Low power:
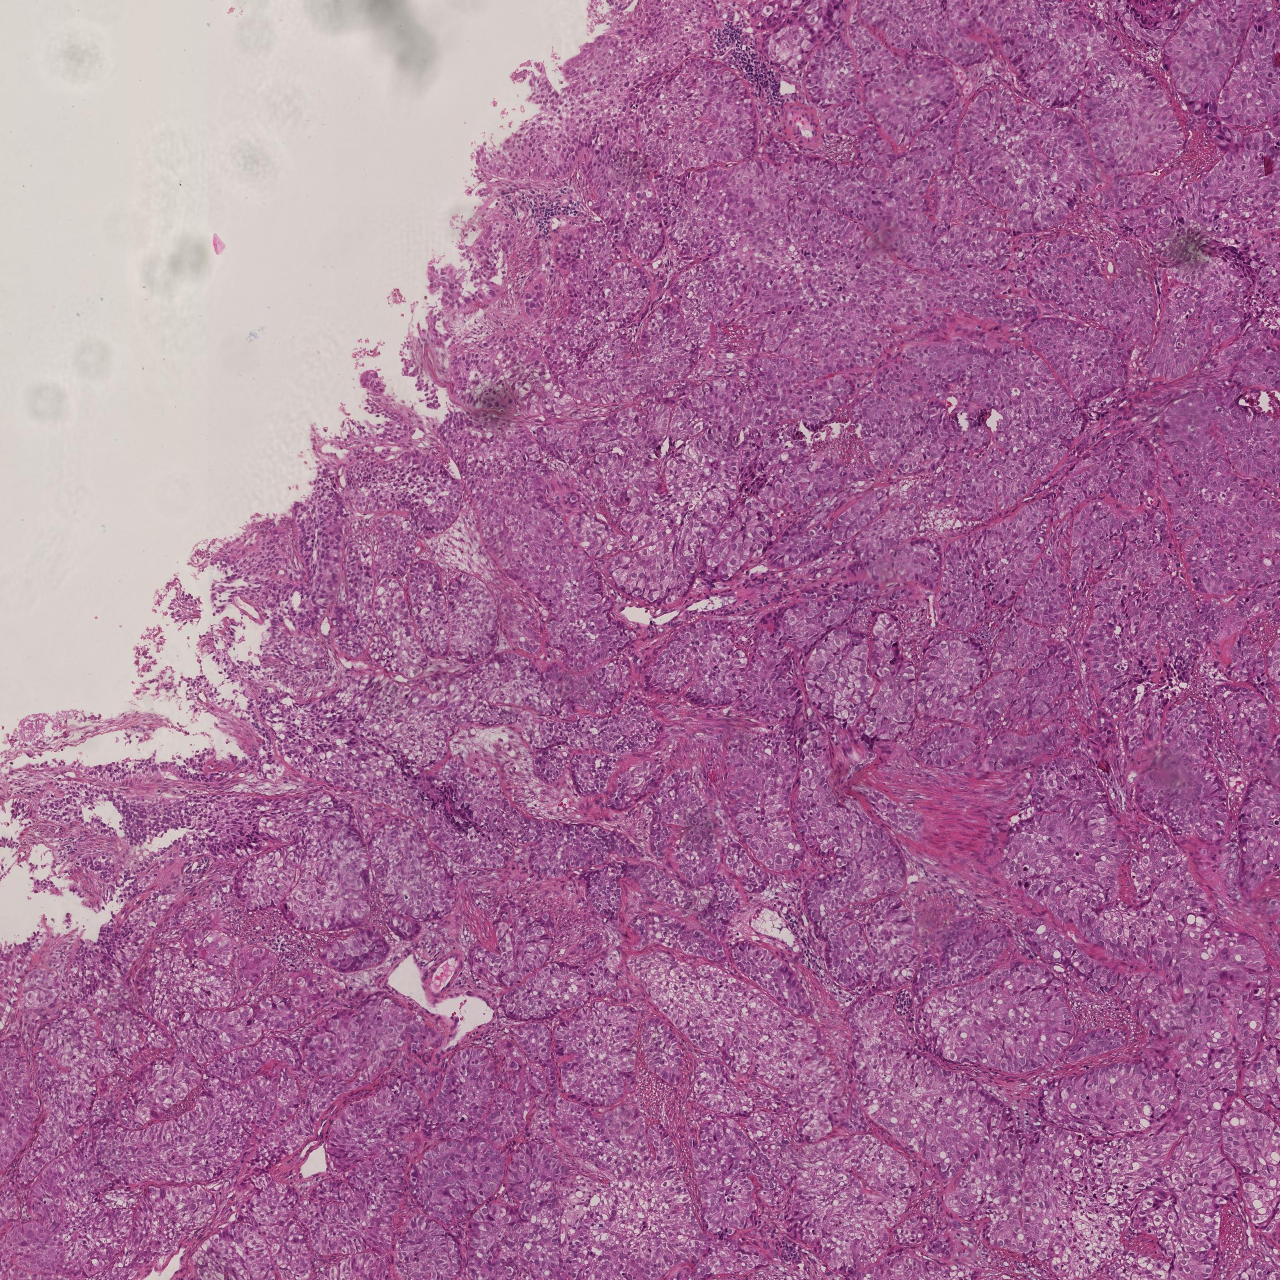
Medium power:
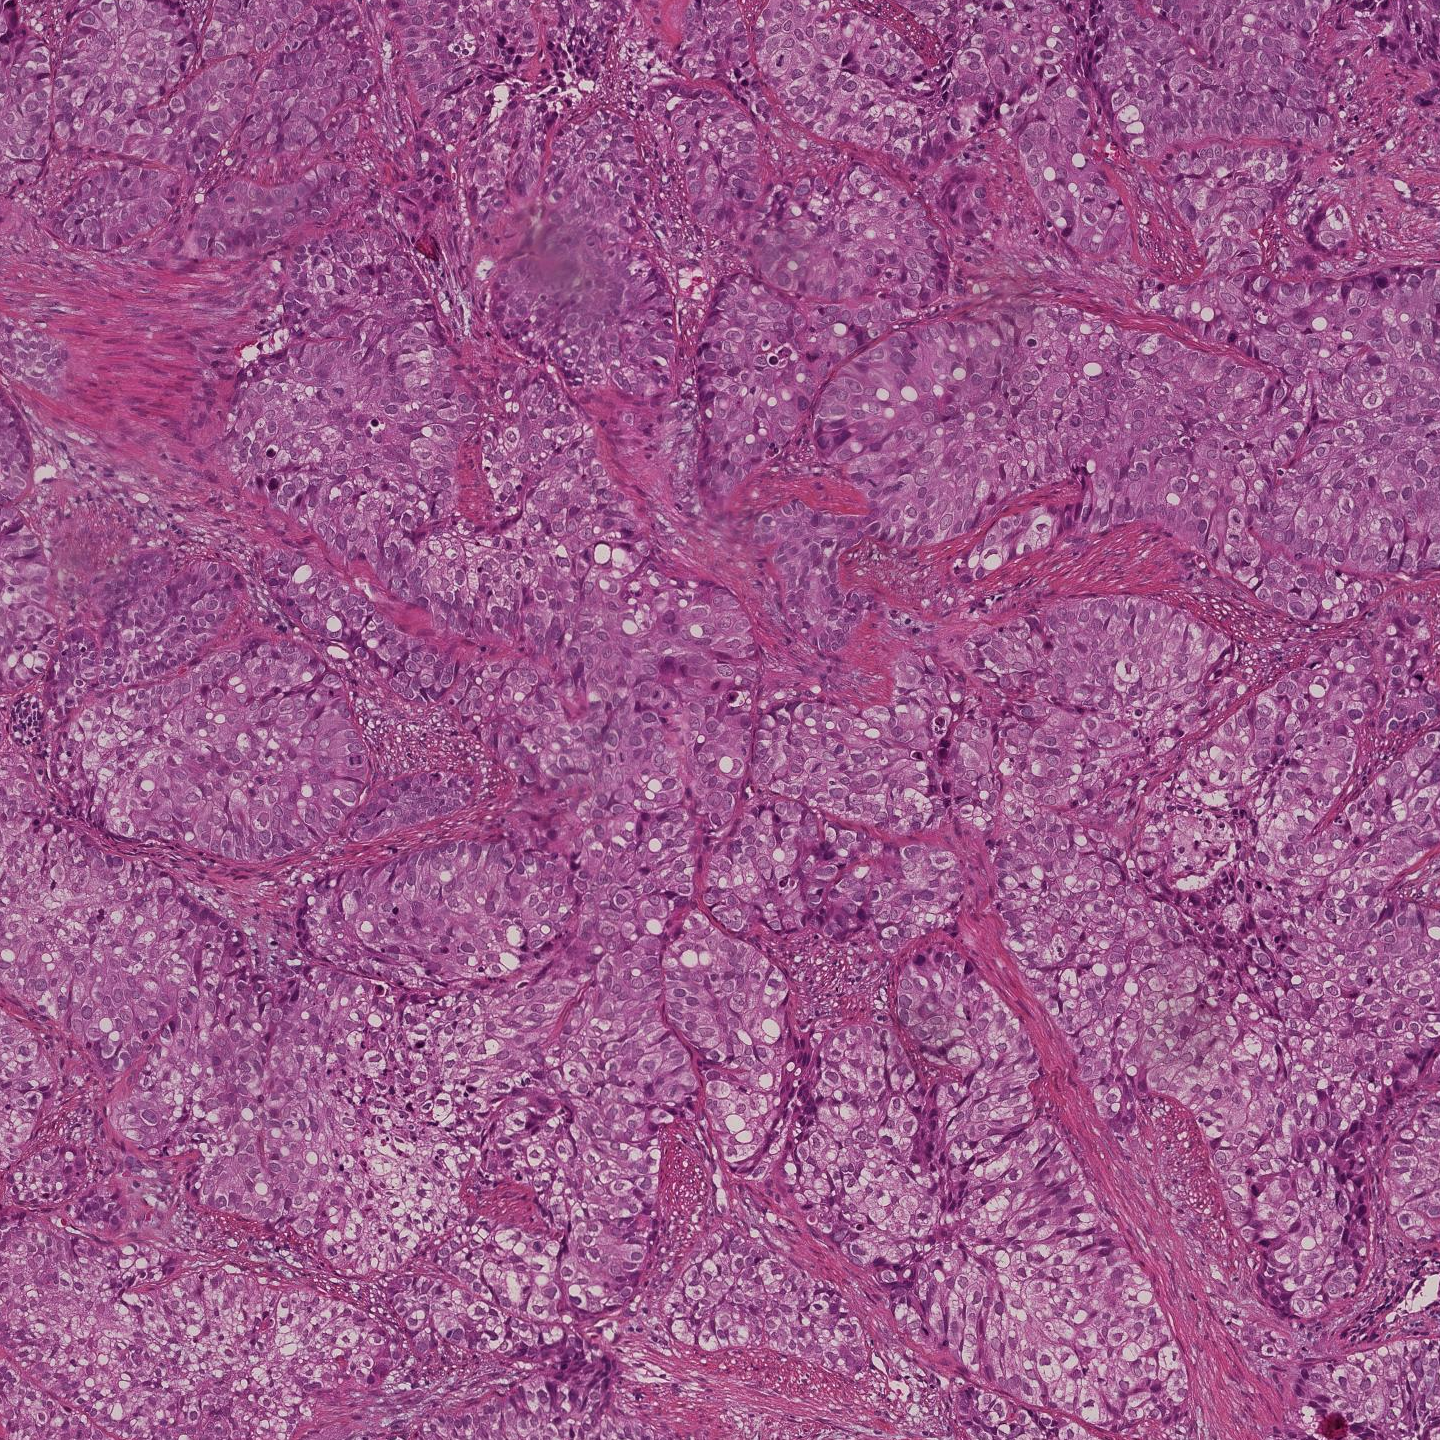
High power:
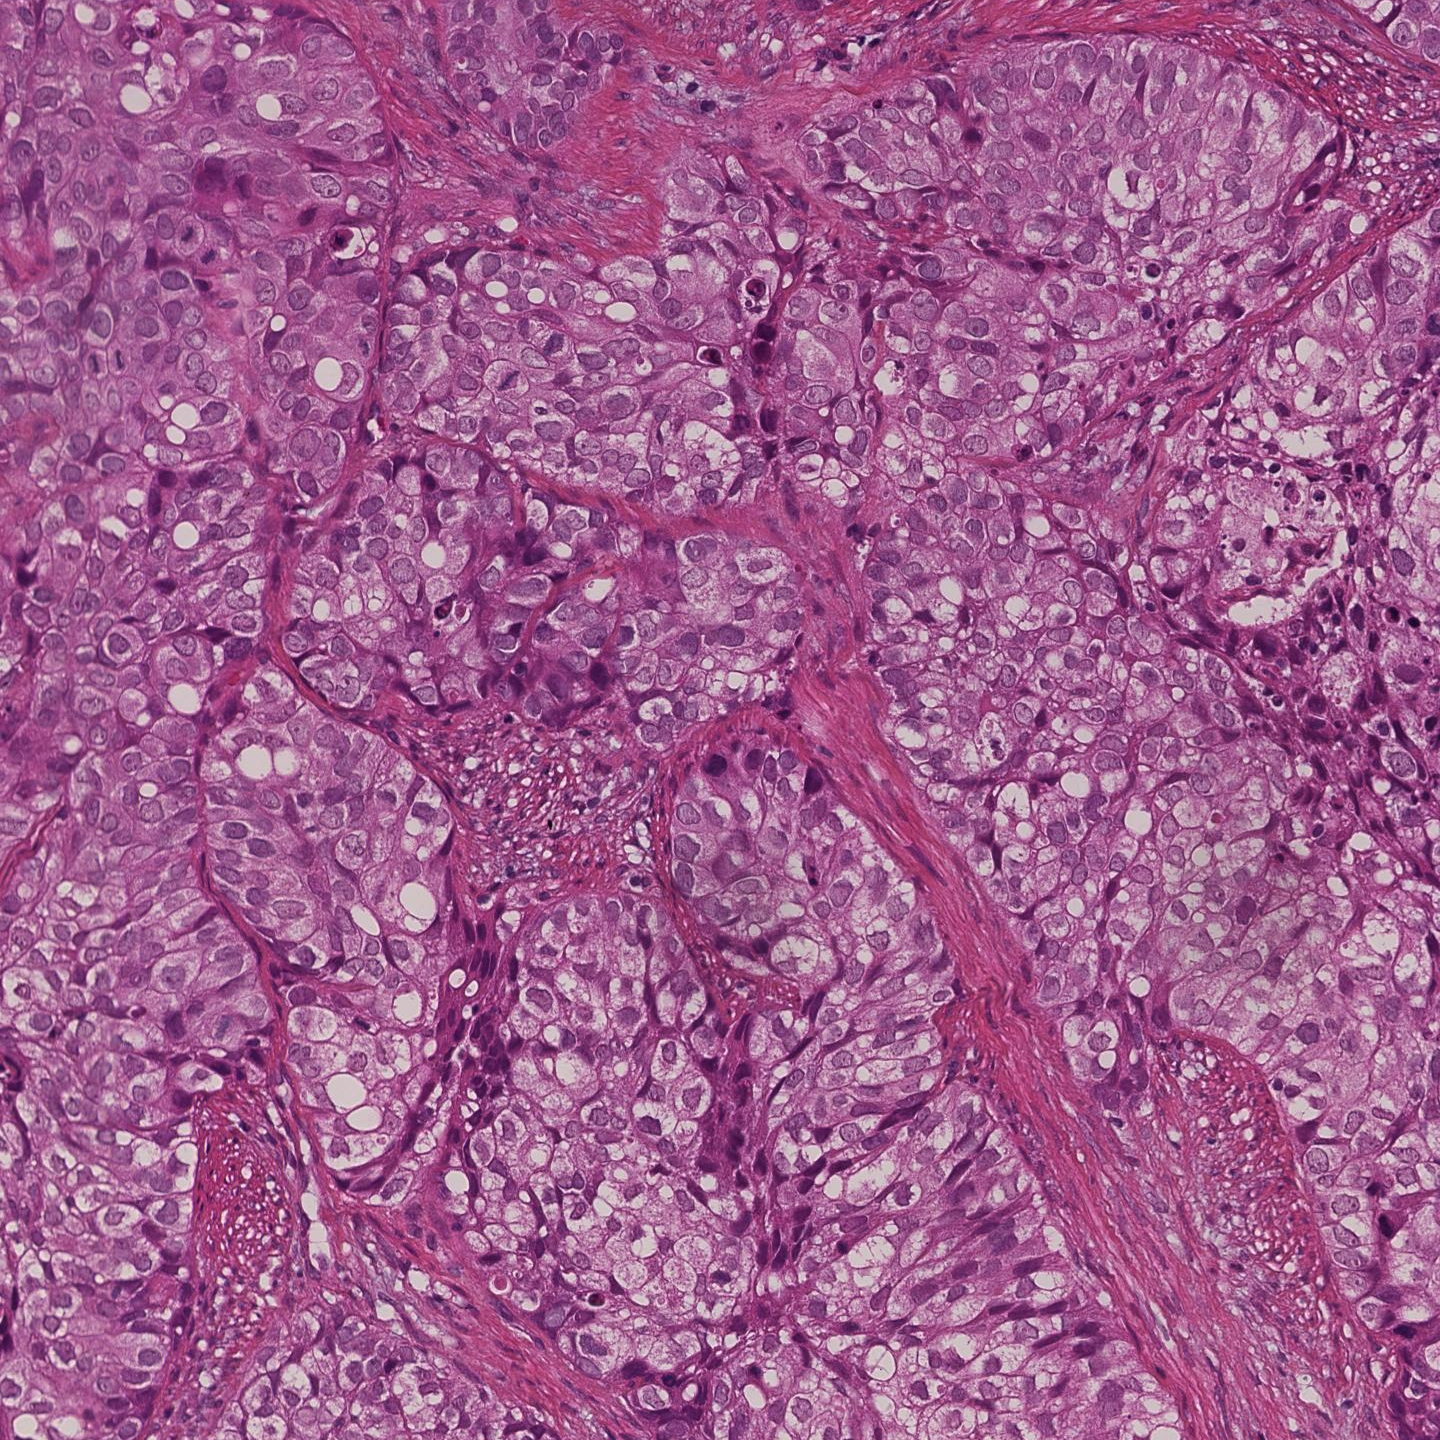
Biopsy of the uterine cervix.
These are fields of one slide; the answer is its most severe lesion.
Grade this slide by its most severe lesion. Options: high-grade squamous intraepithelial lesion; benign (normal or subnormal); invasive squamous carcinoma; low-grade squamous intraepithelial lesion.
Invasive squamous carcinoma.